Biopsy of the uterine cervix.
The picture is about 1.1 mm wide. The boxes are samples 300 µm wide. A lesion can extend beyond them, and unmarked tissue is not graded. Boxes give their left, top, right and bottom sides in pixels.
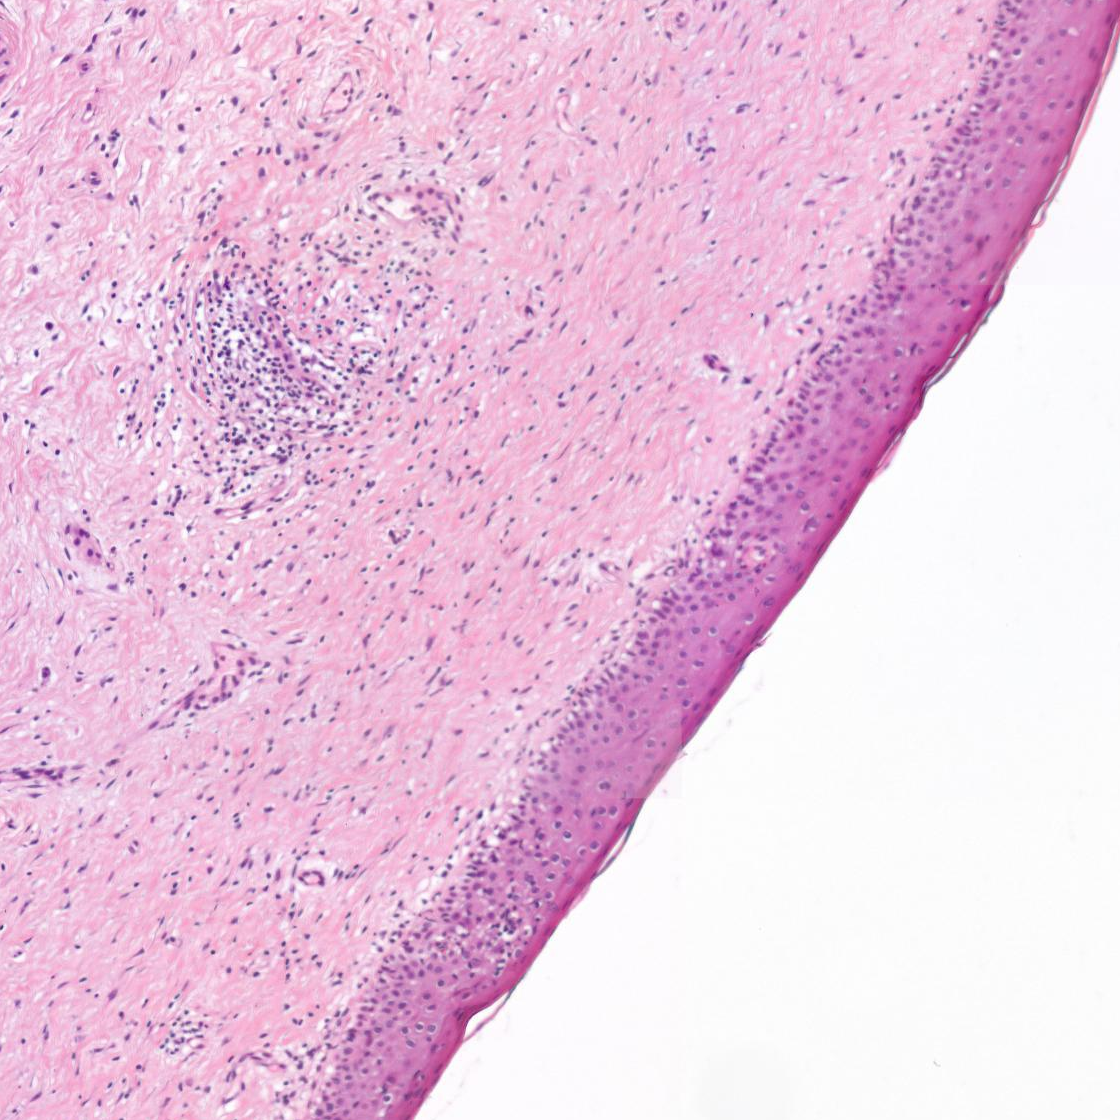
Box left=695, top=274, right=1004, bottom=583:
Benign (normal or subnormal).
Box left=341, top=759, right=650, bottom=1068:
Benign (normal or subnormal).